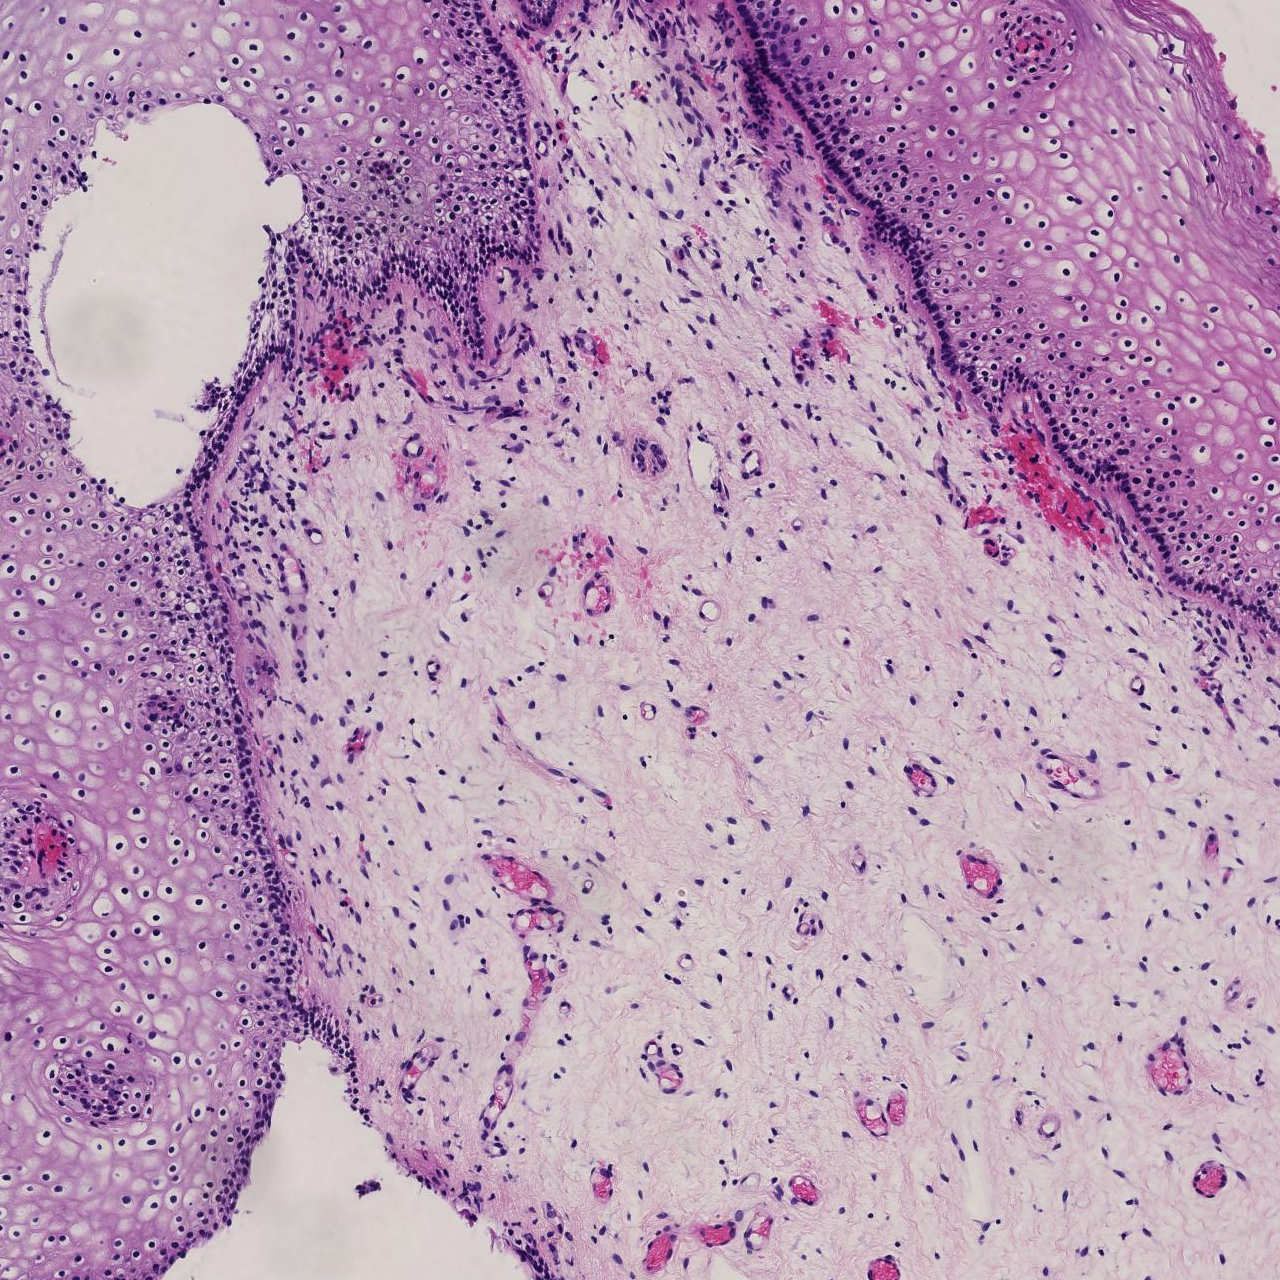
Cervical biopsy.
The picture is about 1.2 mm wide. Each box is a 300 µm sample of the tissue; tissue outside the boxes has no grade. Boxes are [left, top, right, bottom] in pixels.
Benign: [860, 241, 1192, 572]; [36, 577, 368, 908]